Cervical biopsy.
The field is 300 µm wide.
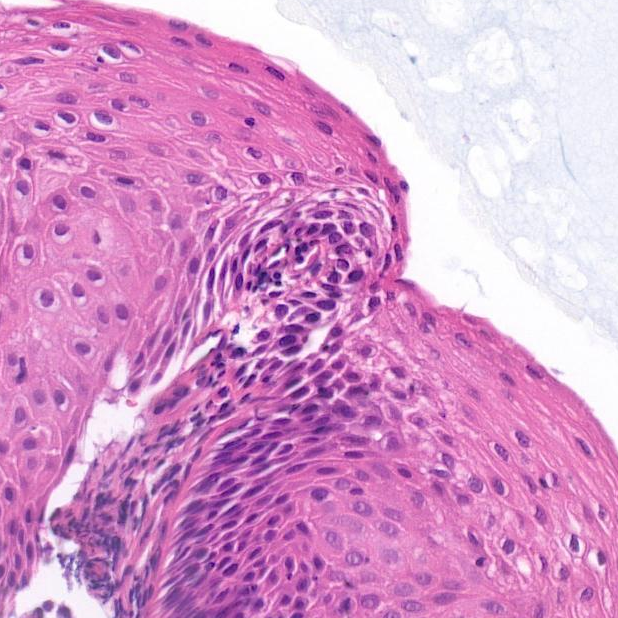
Benign.